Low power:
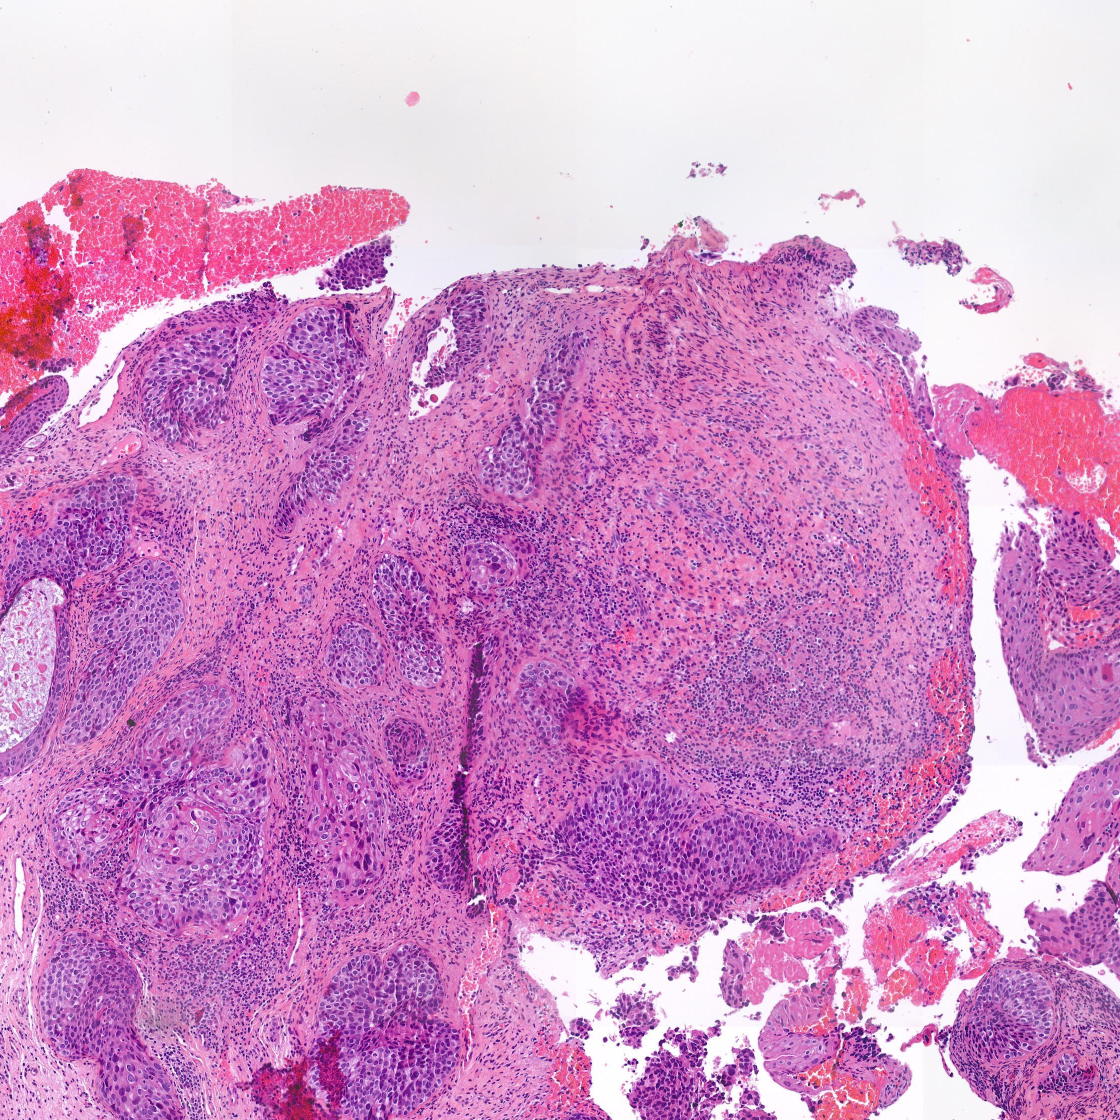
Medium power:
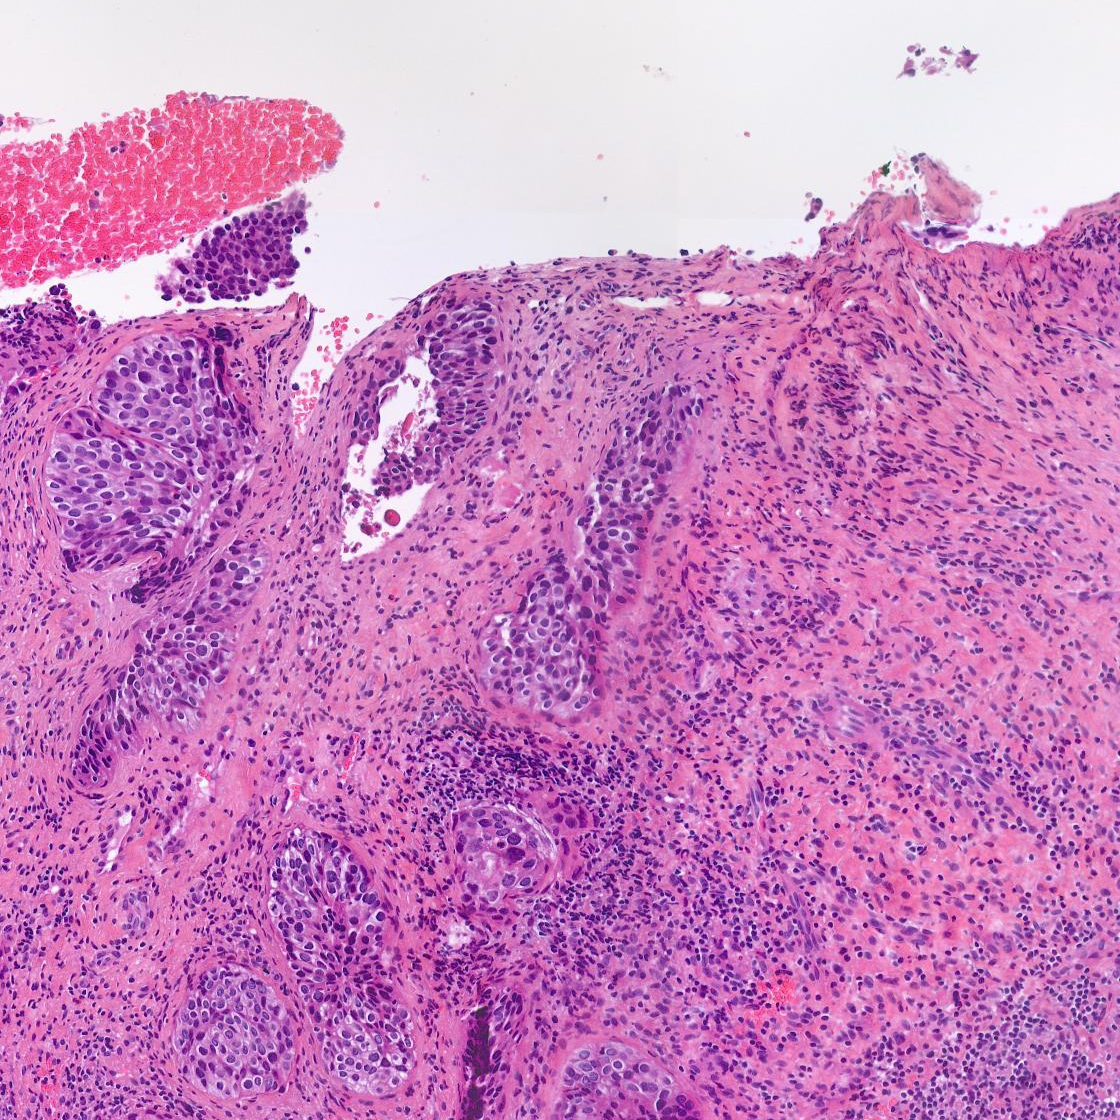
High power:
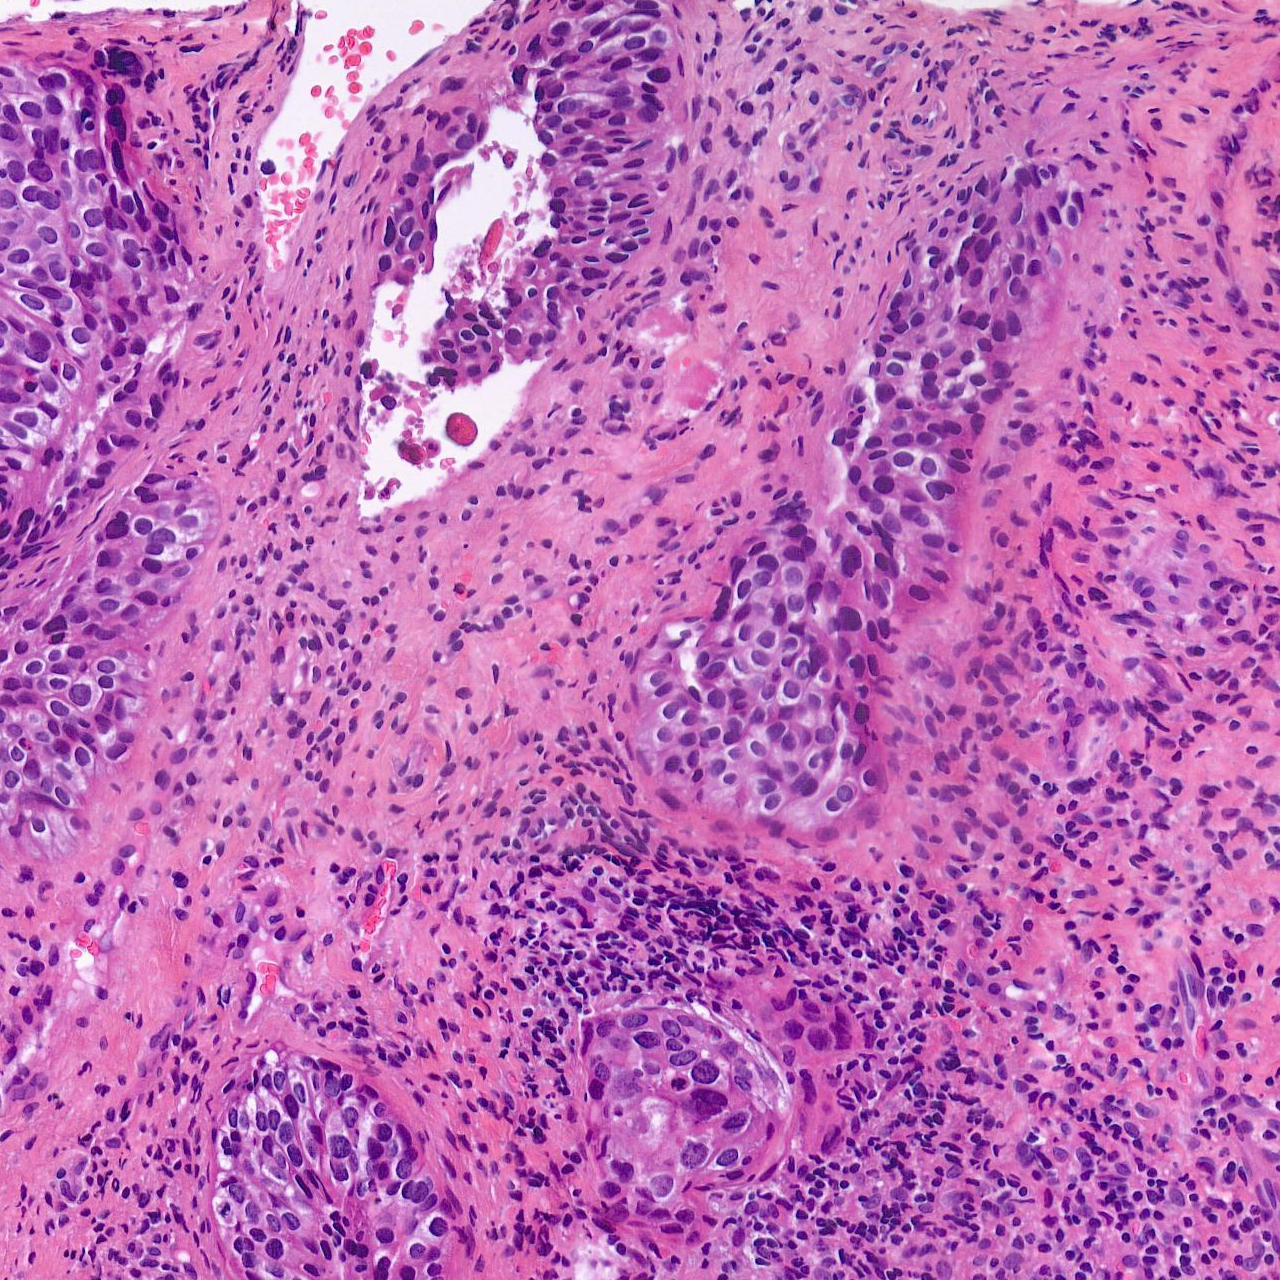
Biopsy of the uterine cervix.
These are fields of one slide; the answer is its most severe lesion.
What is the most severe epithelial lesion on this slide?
Most severe finding on the slide: invasive cancer (squamous carcinoma).